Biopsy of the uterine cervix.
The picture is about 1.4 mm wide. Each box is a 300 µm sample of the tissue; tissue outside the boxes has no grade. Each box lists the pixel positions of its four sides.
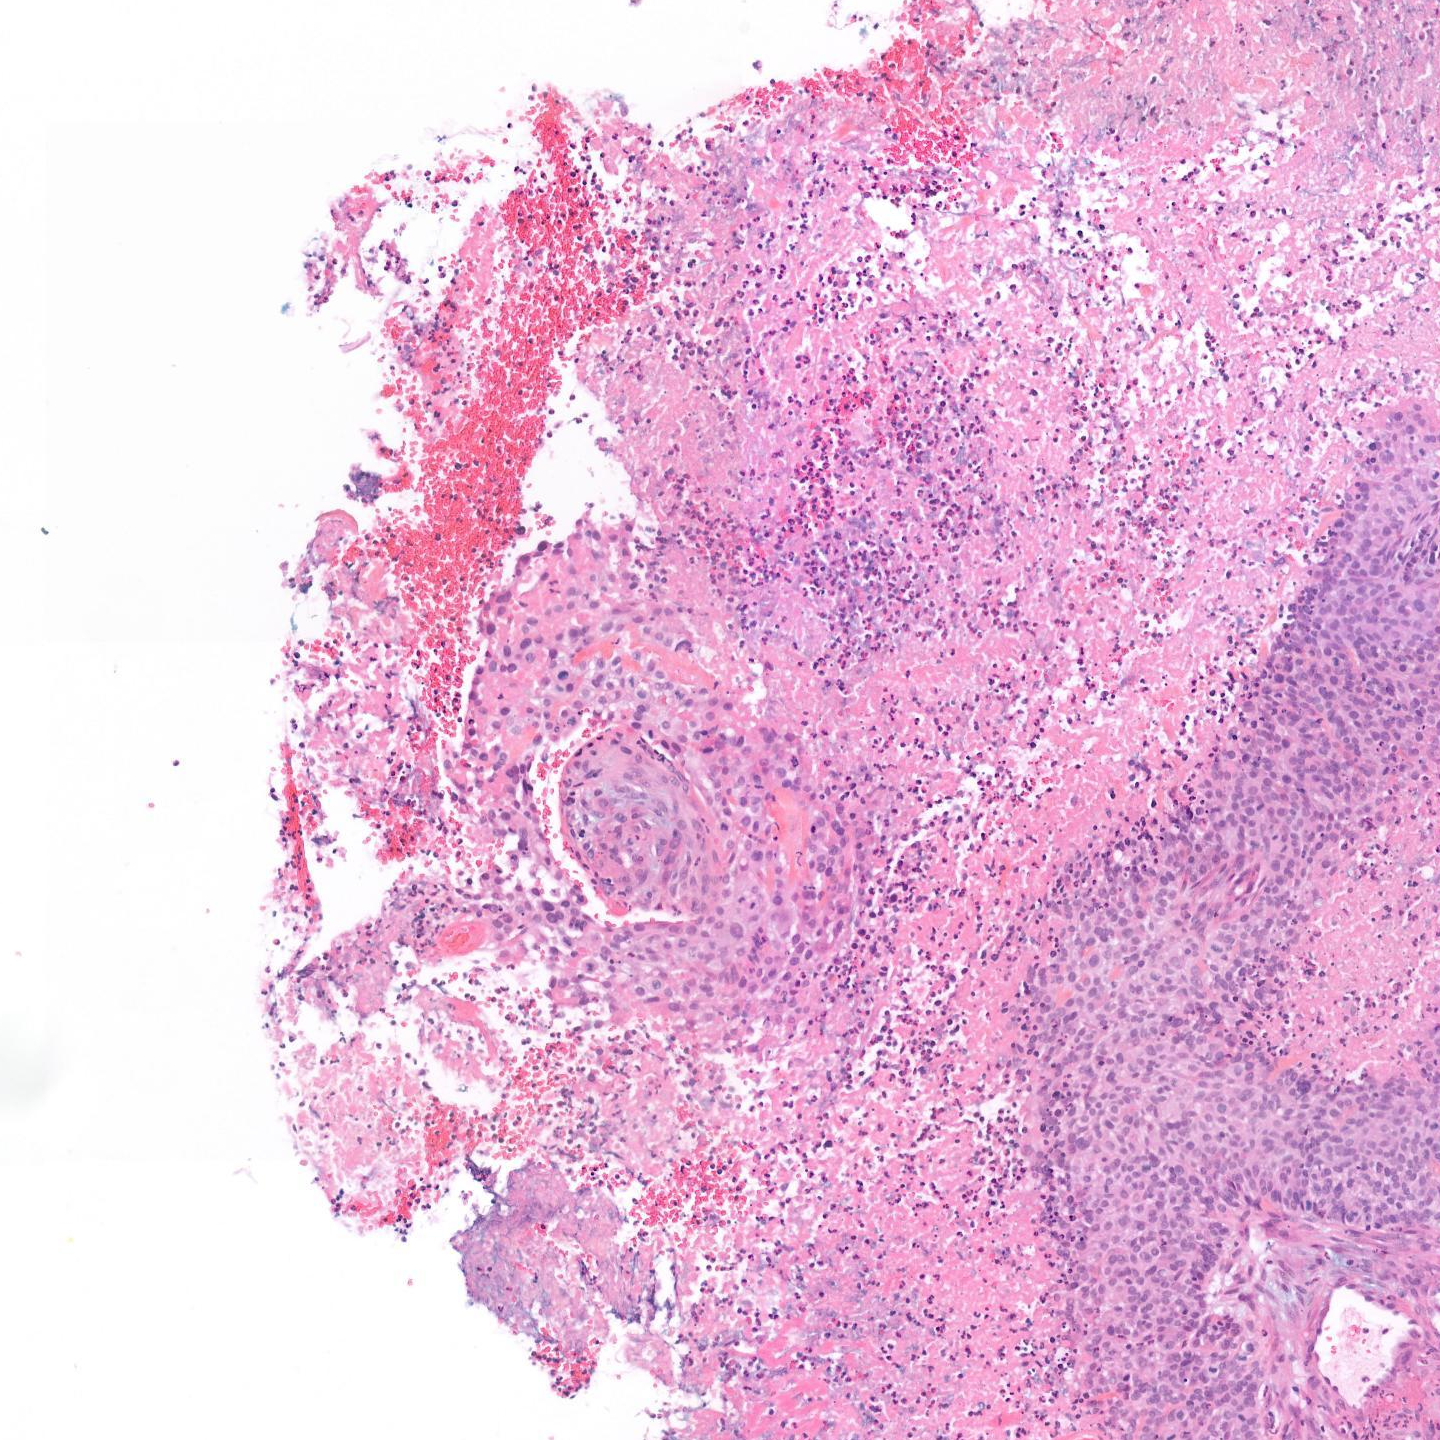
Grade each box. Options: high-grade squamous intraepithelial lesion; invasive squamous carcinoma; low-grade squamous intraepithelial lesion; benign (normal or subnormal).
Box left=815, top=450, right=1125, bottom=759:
Invasive squamous carcinoma.
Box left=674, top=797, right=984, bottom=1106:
Invasive squamous carcinoma.